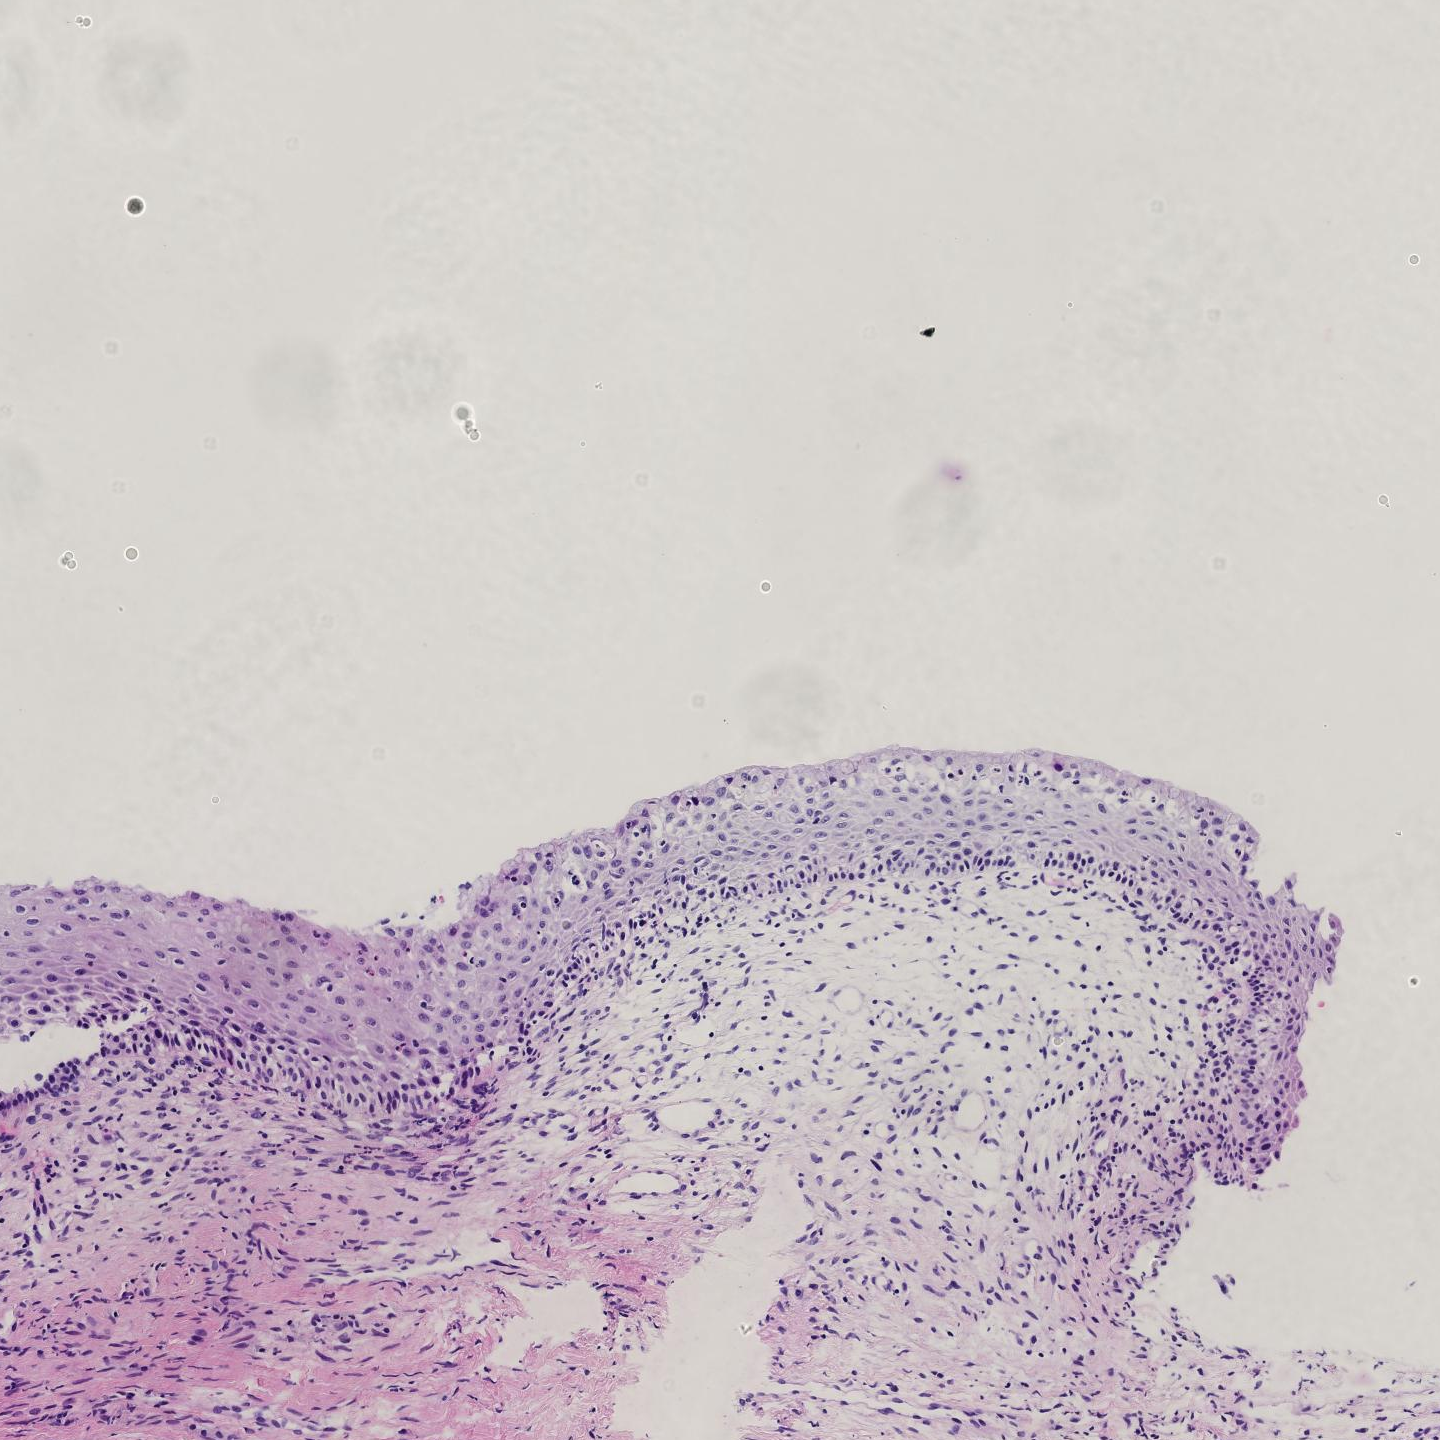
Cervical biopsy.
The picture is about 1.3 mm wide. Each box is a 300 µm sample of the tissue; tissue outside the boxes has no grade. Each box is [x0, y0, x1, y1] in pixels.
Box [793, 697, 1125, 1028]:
Benign (normal or subnormal).